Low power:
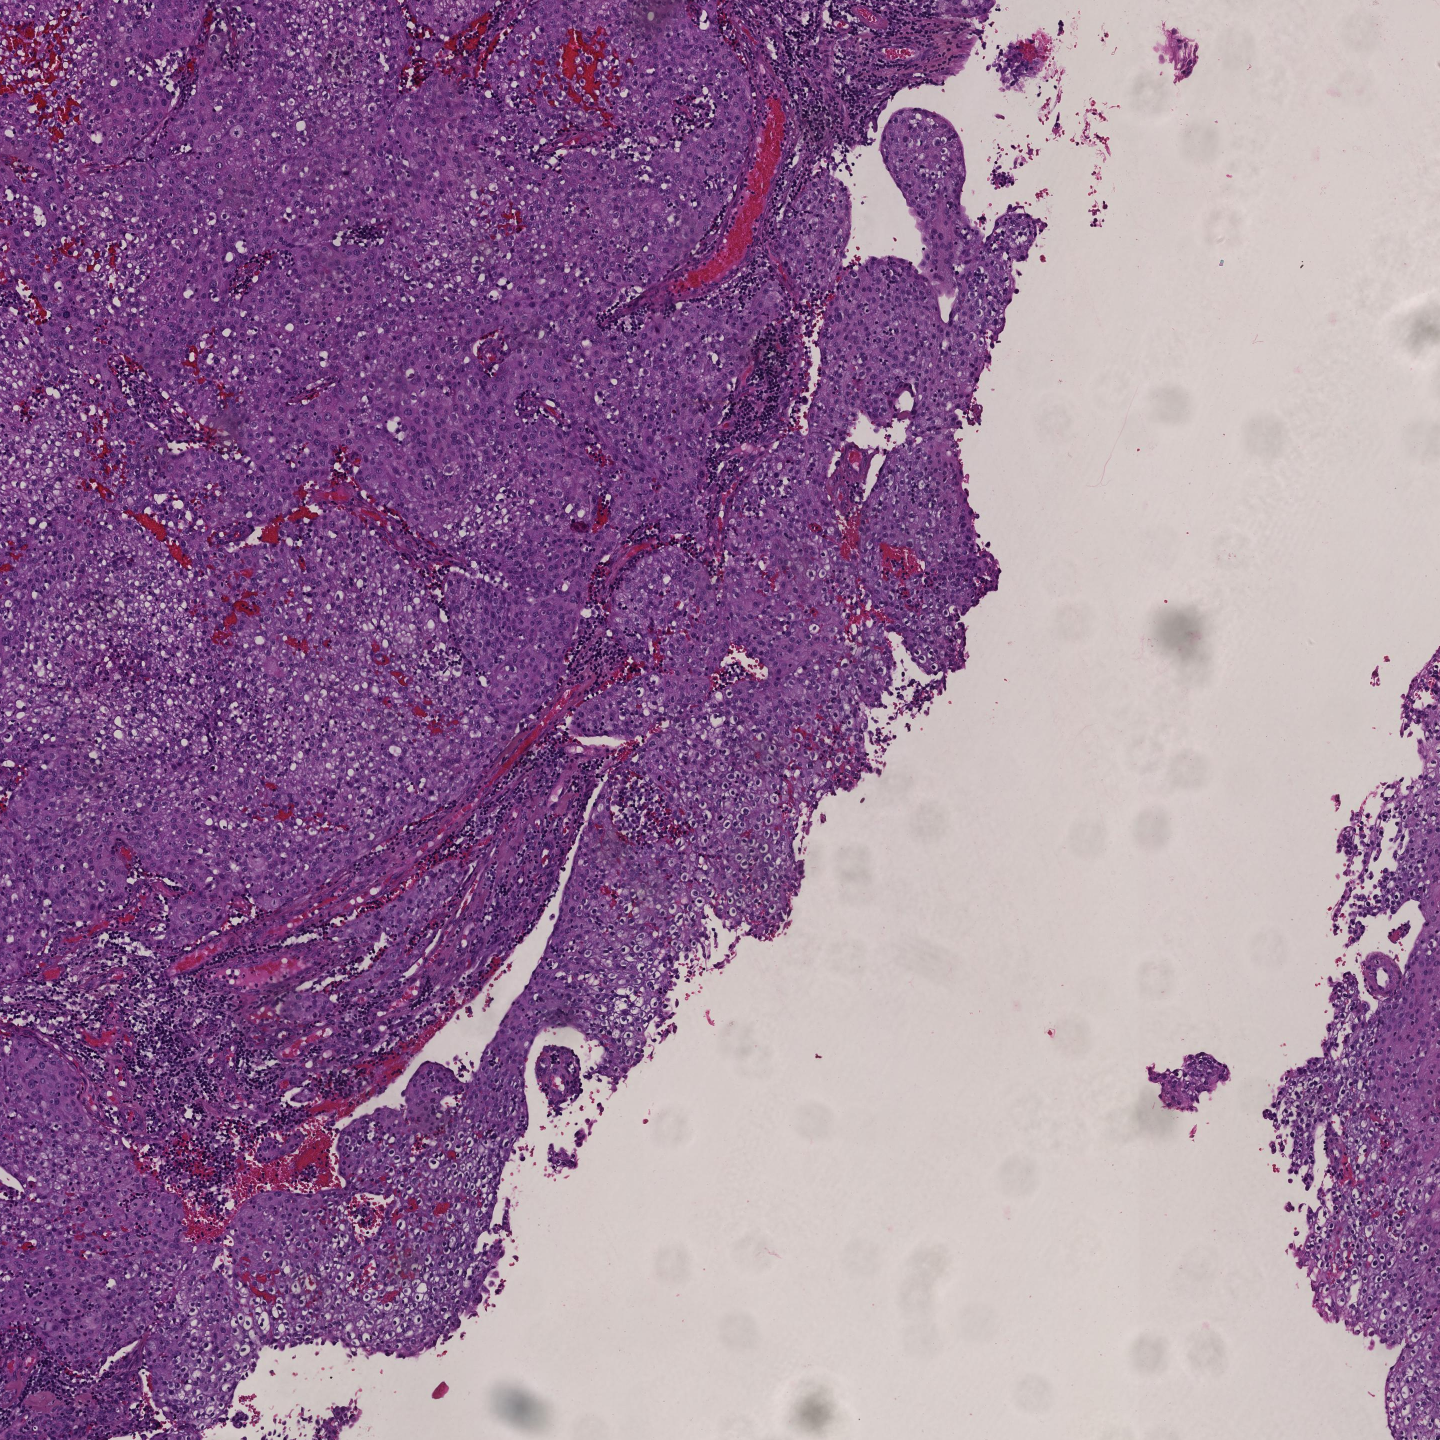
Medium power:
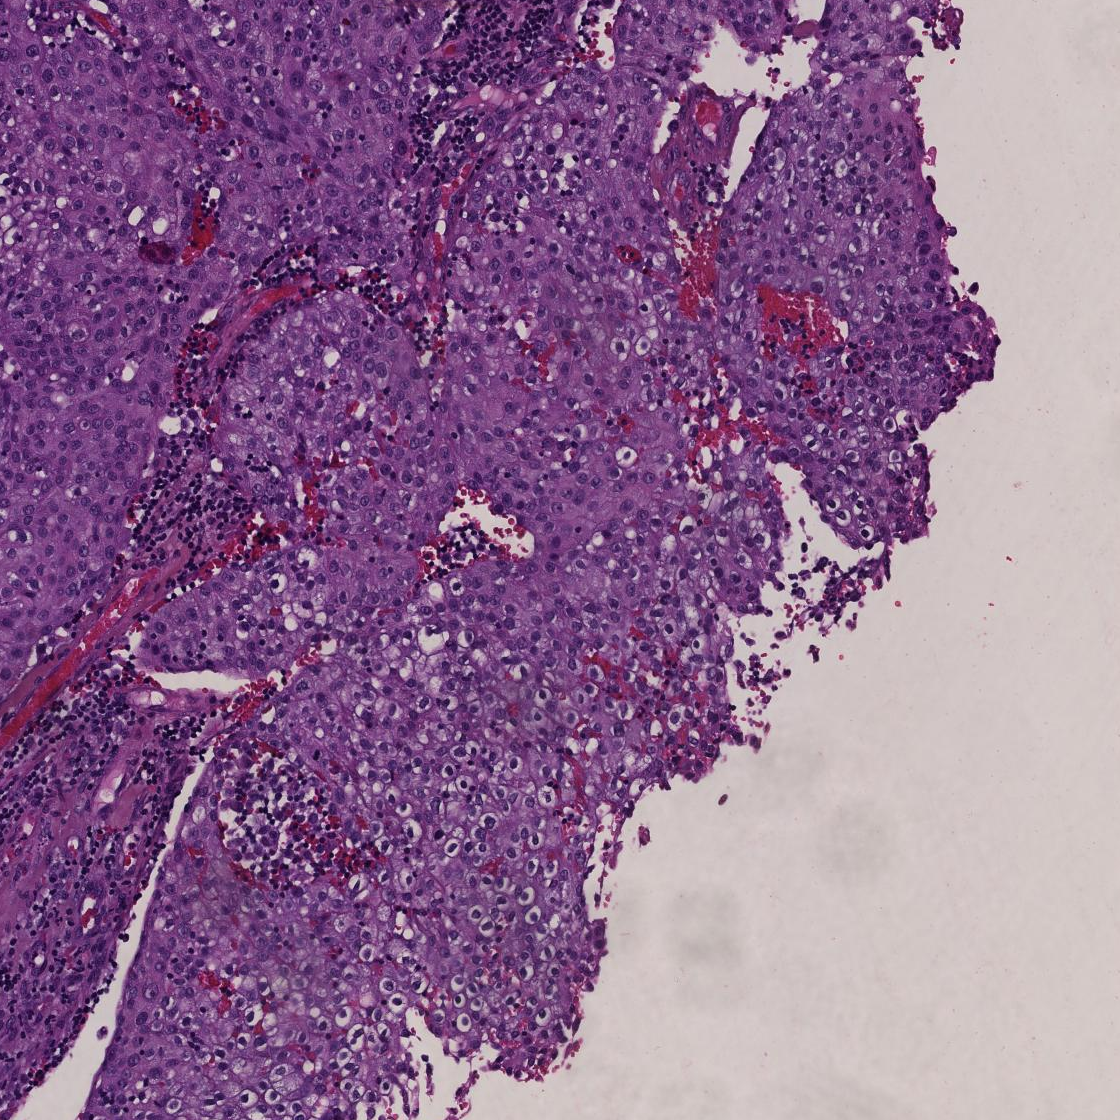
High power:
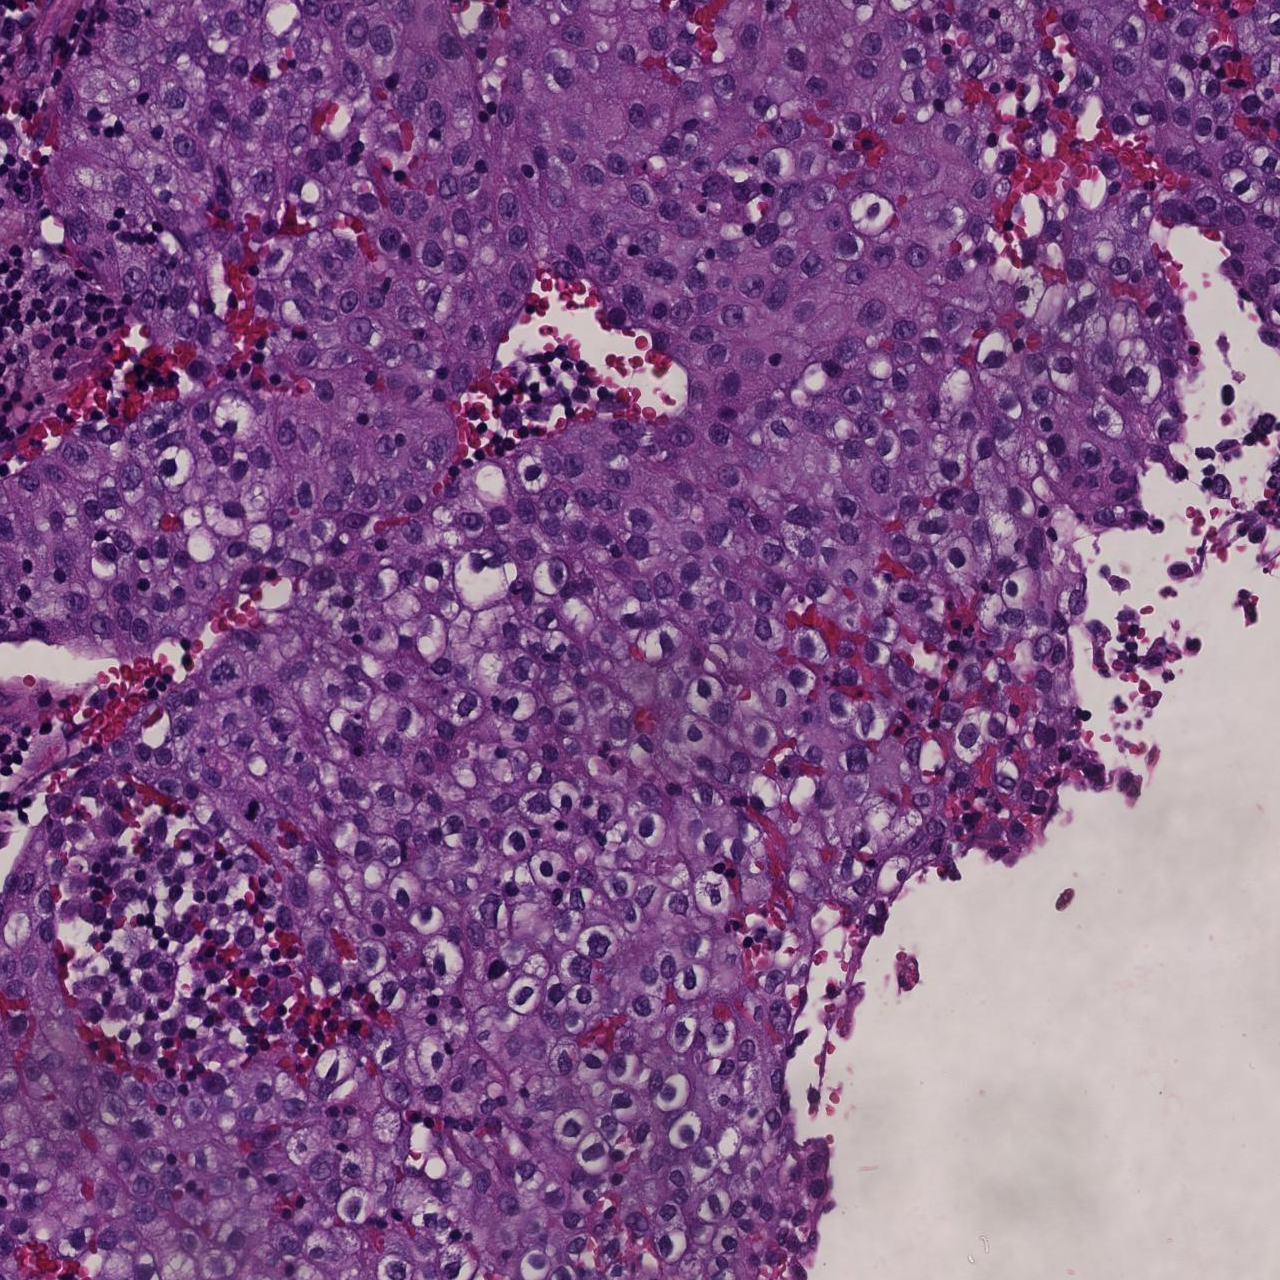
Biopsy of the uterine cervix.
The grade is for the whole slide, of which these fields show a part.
Most severe finding on the slide: invasive squamous carcinoma.